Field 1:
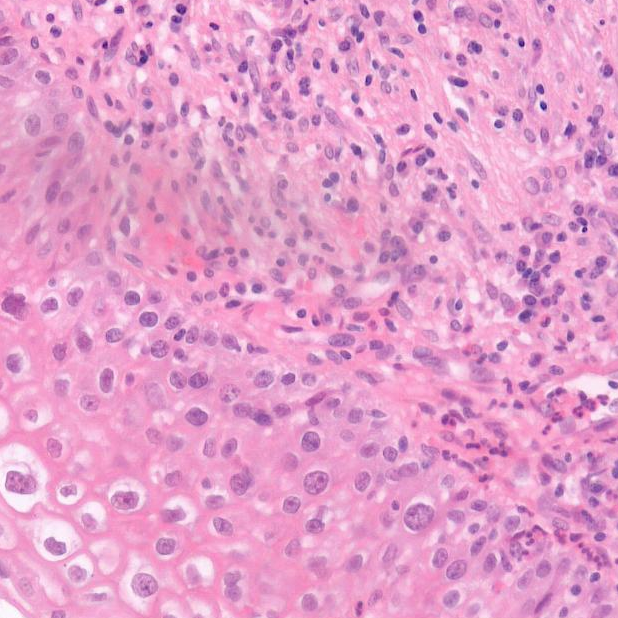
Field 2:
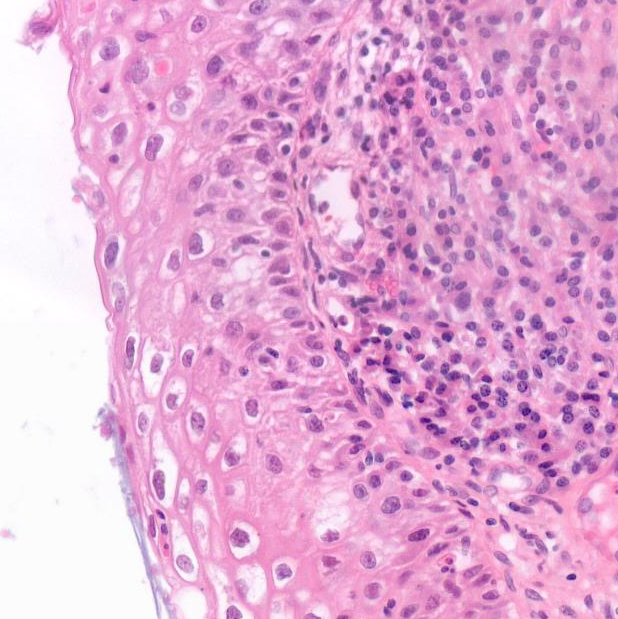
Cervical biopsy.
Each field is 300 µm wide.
Field 1: LSIL (low-grade squamous intraepithelial lesion).
Field 2: LSIL (low-grade squamous intraepithelial lesion).